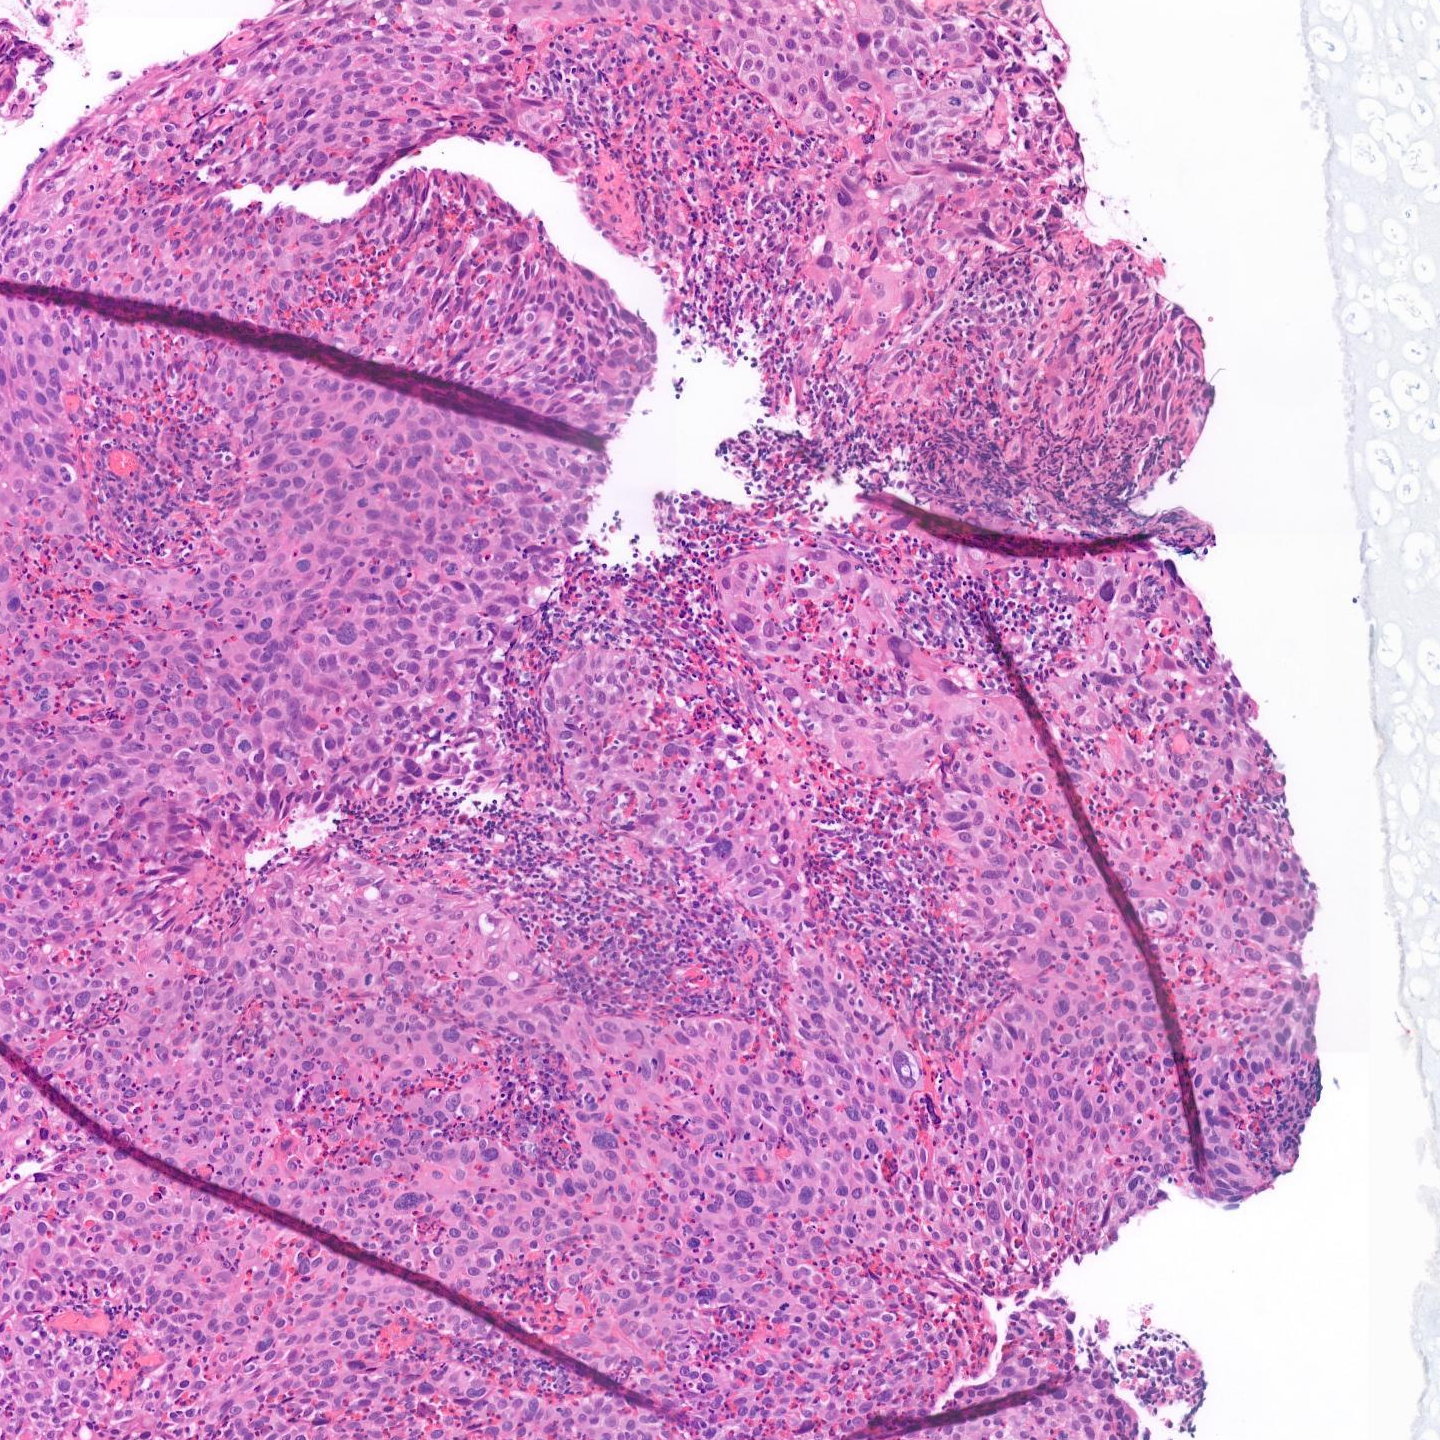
Biopsy of the uterine cervix.
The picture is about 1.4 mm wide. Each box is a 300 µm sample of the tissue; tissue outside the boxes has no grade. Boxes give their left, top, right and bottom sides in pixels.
Invasive cancer (squamous carcinoma): left=458, top=733, right=768, bottom=1043